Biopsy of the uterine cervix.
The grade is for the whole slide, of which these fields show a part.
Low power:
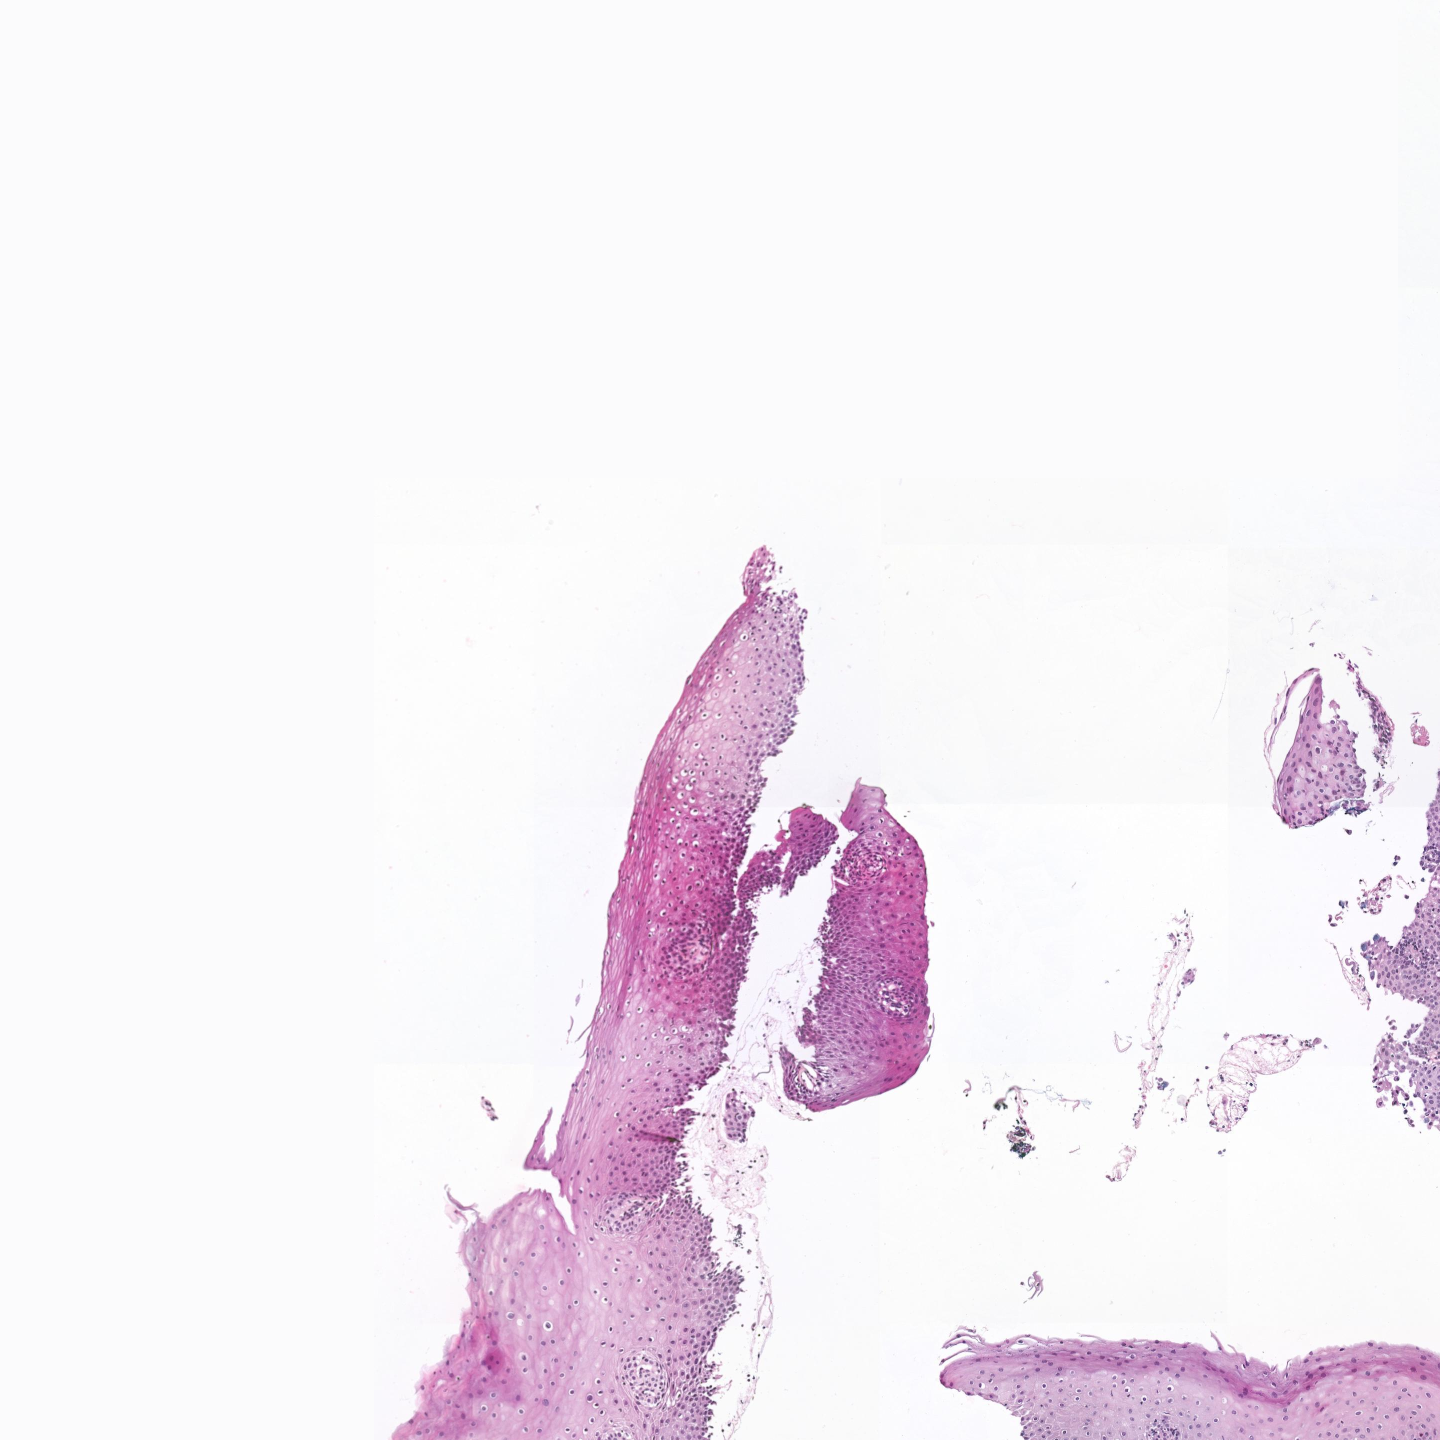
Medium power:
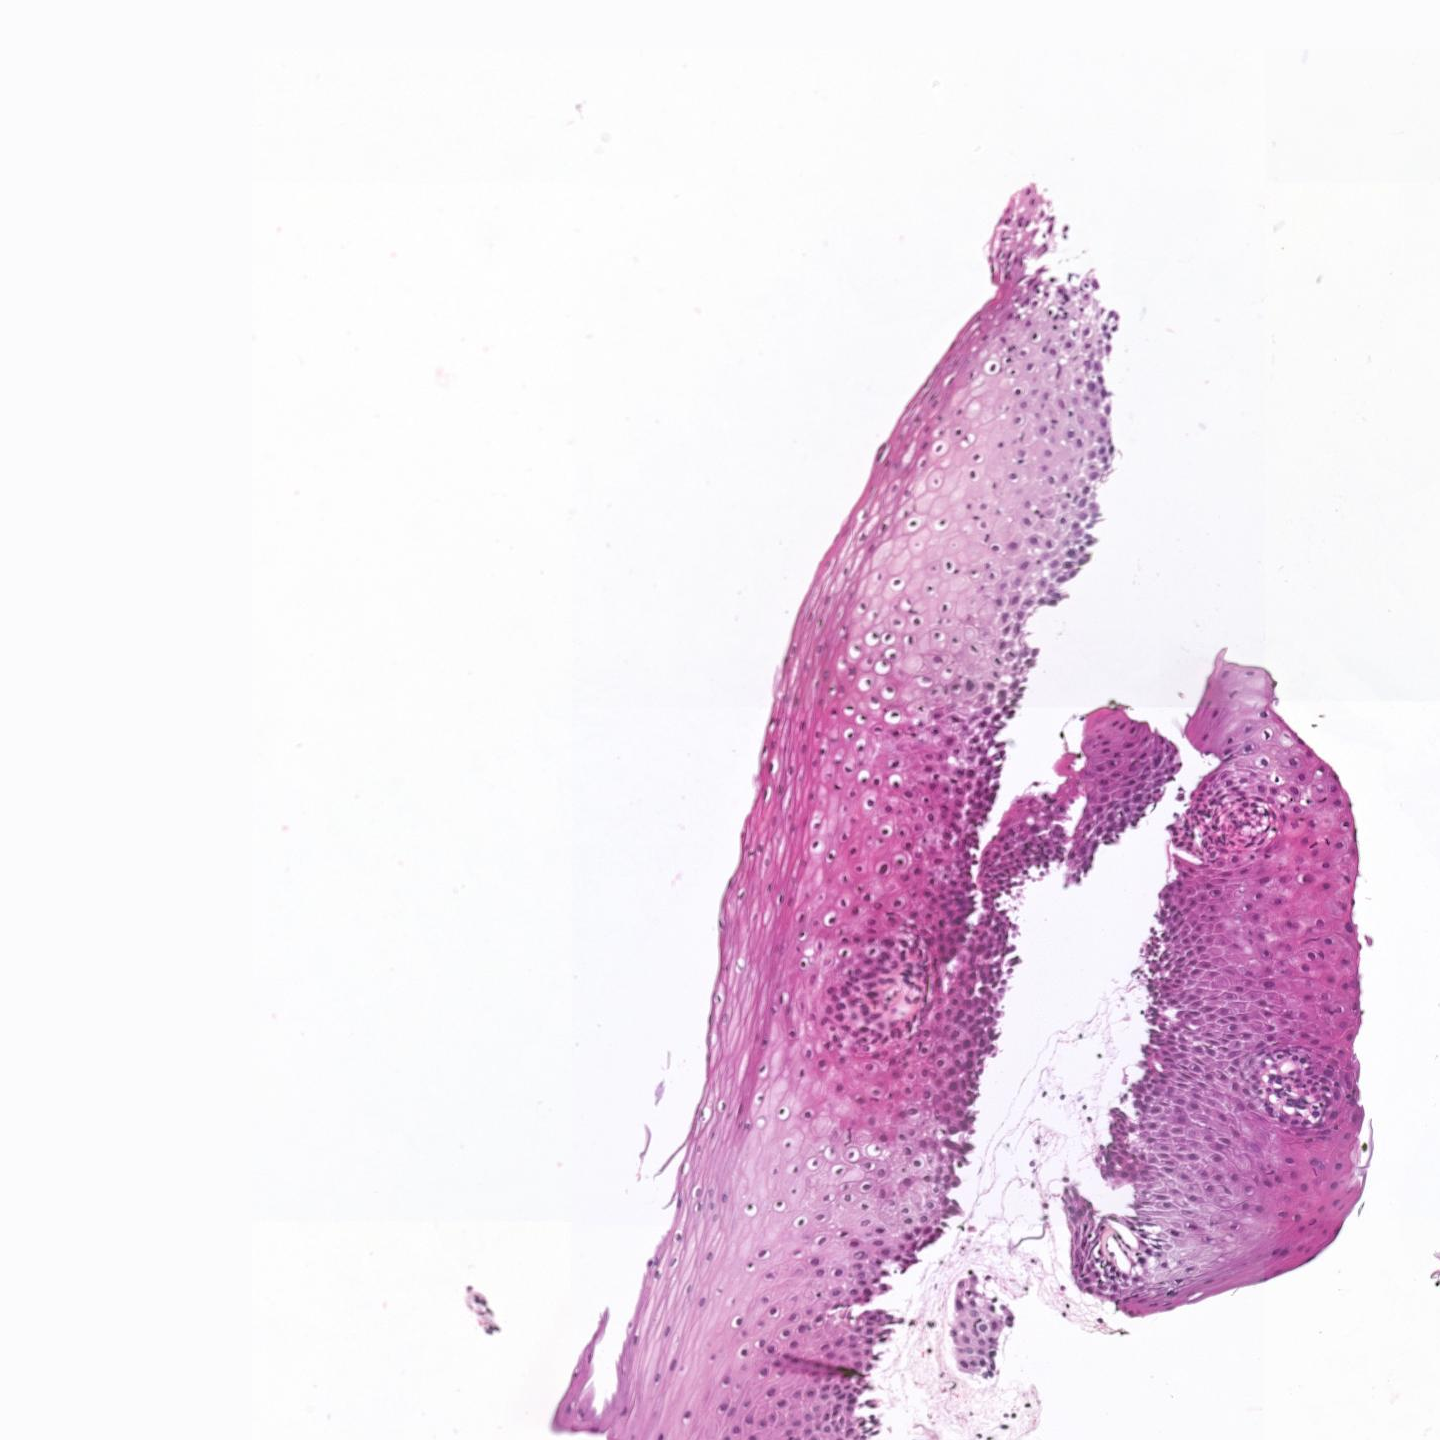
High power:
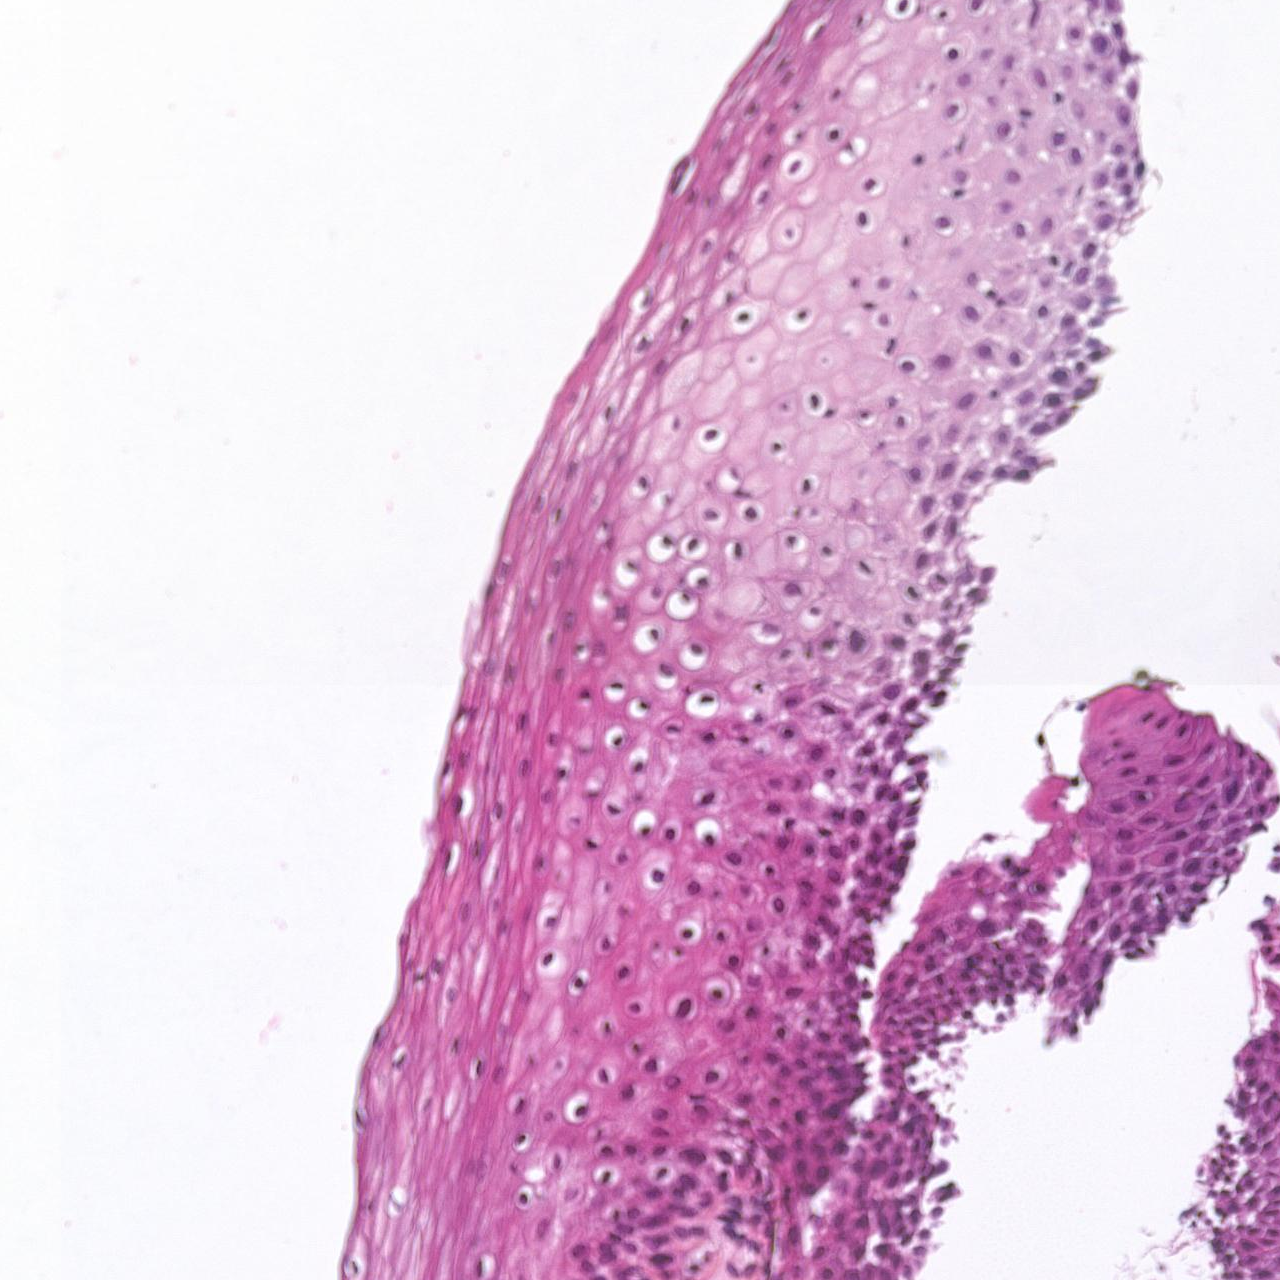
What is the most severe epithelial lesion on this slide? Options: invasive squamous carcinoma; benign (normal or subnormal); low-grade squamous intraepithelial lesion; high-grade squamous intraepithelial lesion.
Low-grade squamous intraepithelial lesion.